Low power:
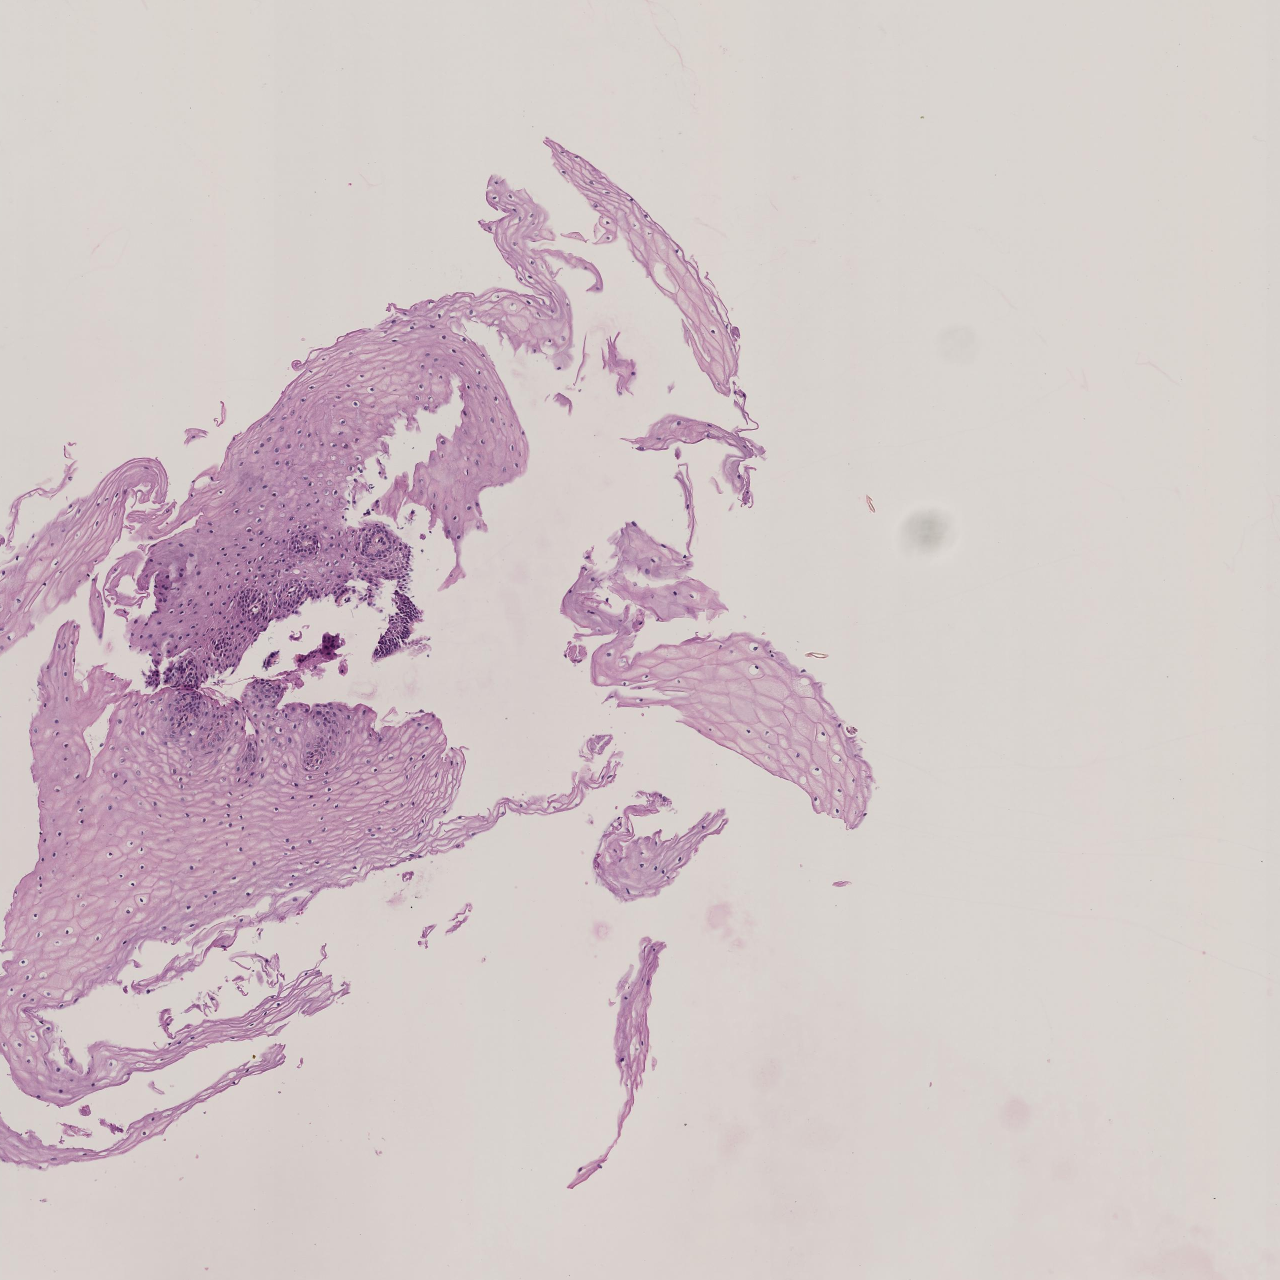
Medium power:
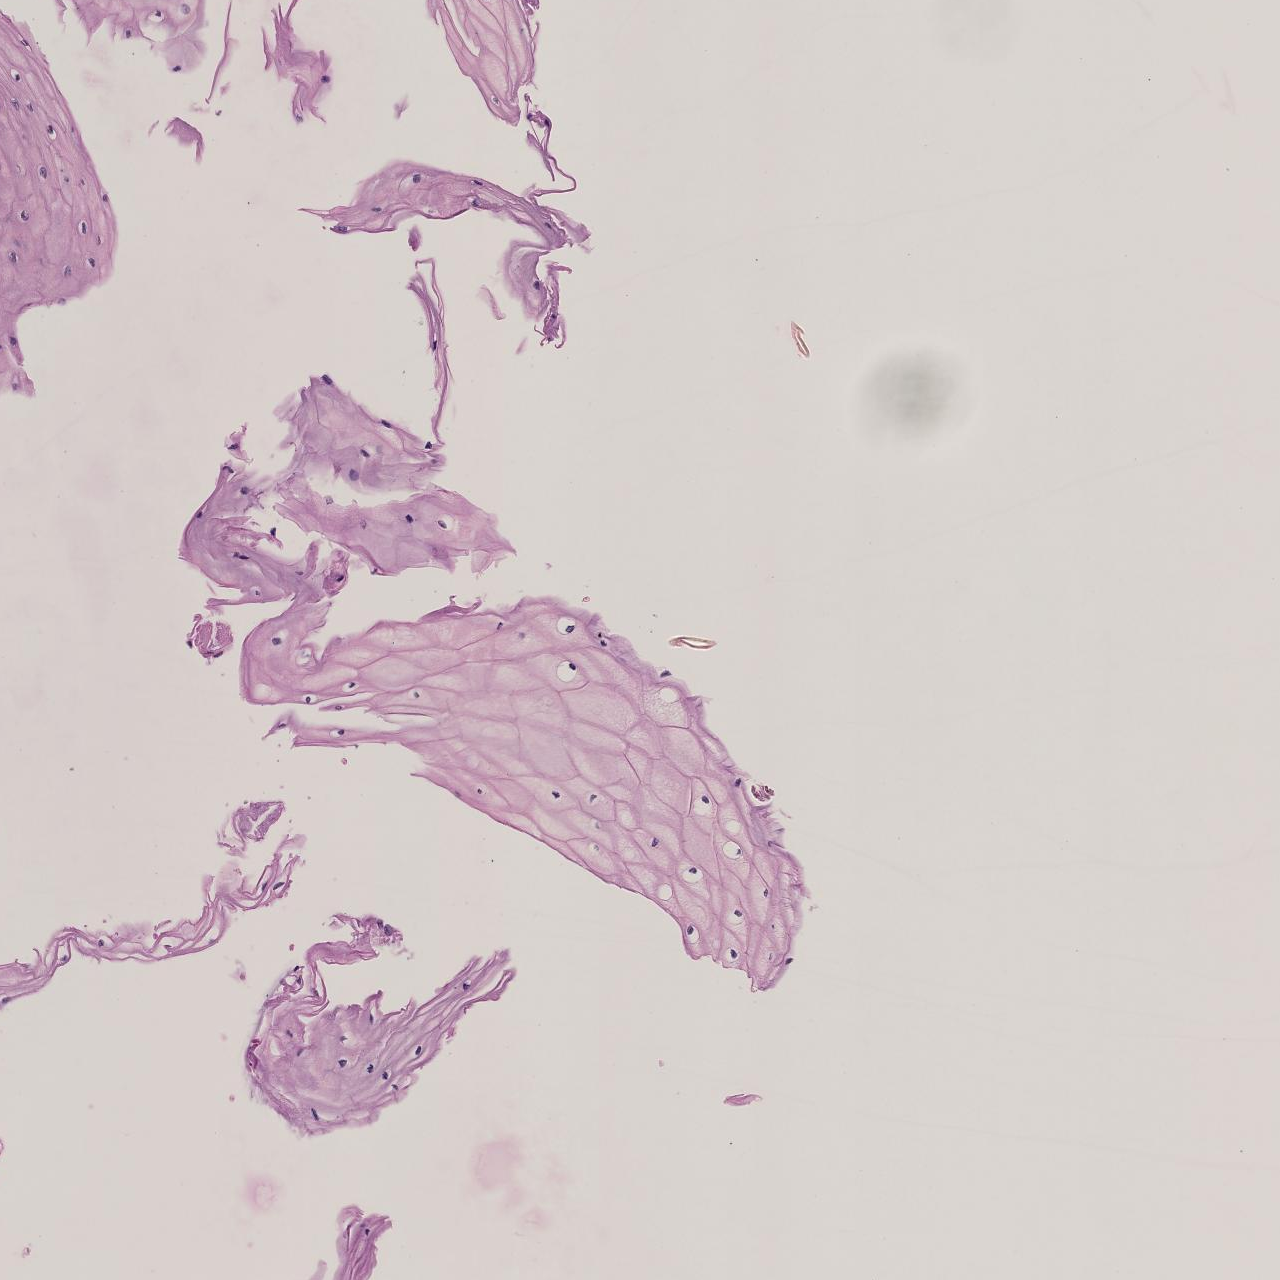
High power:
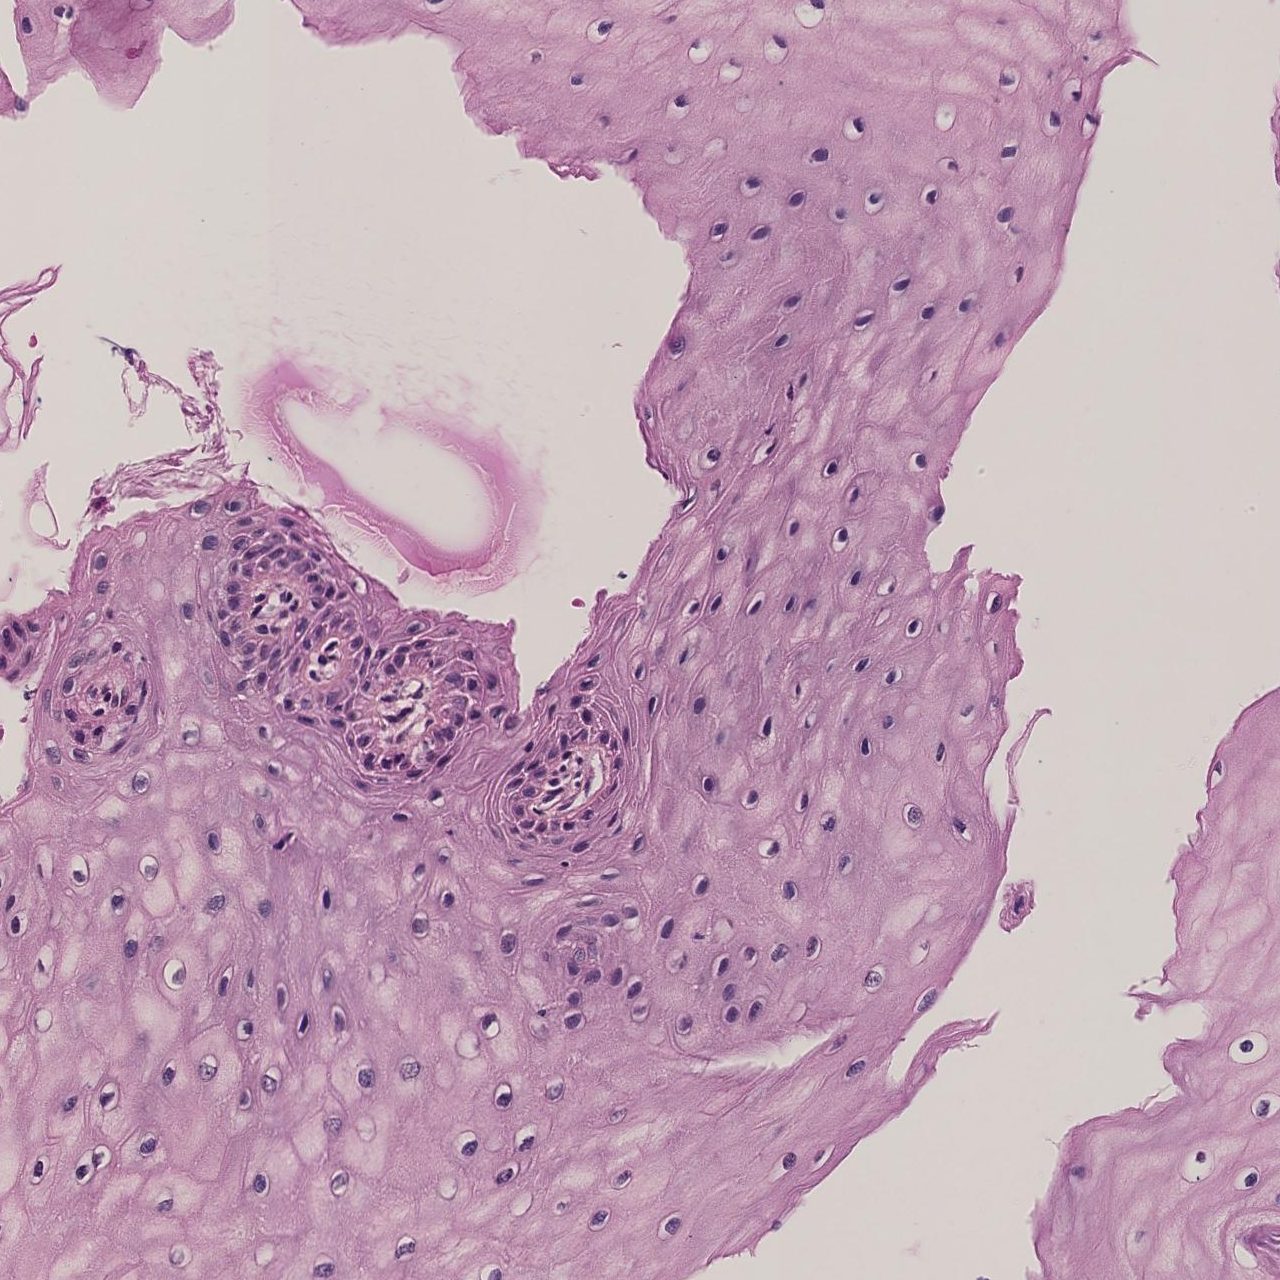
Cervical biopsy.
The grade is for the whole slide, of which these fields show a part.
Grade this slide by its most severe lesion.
Slide grade: benign.